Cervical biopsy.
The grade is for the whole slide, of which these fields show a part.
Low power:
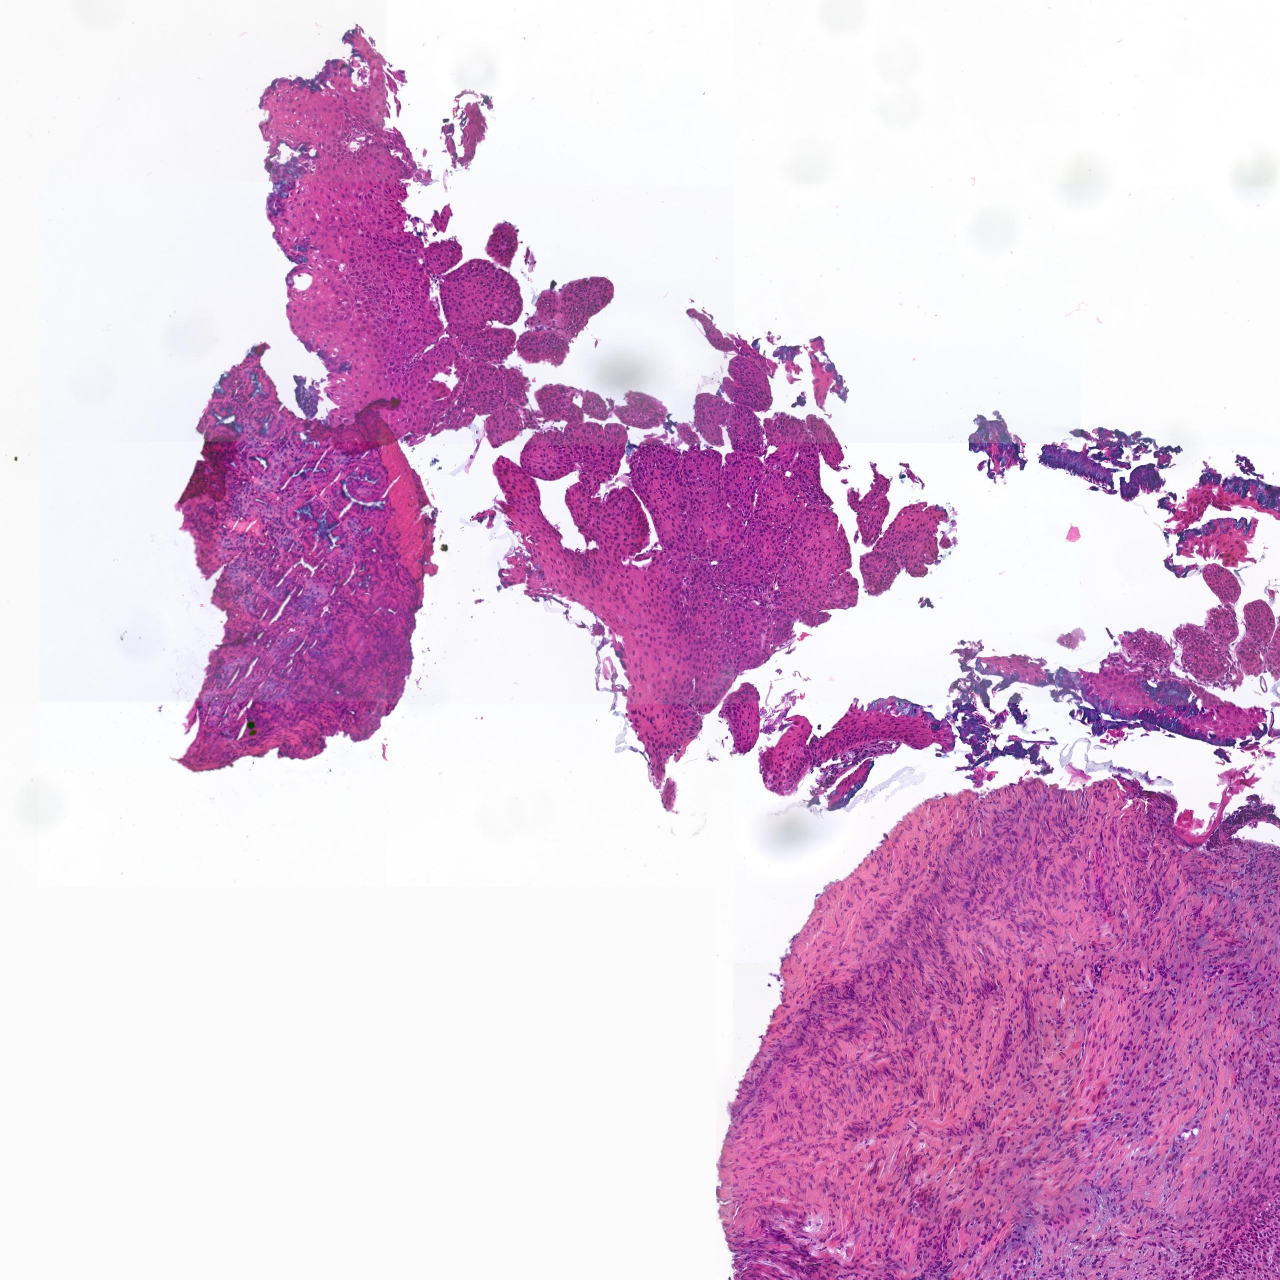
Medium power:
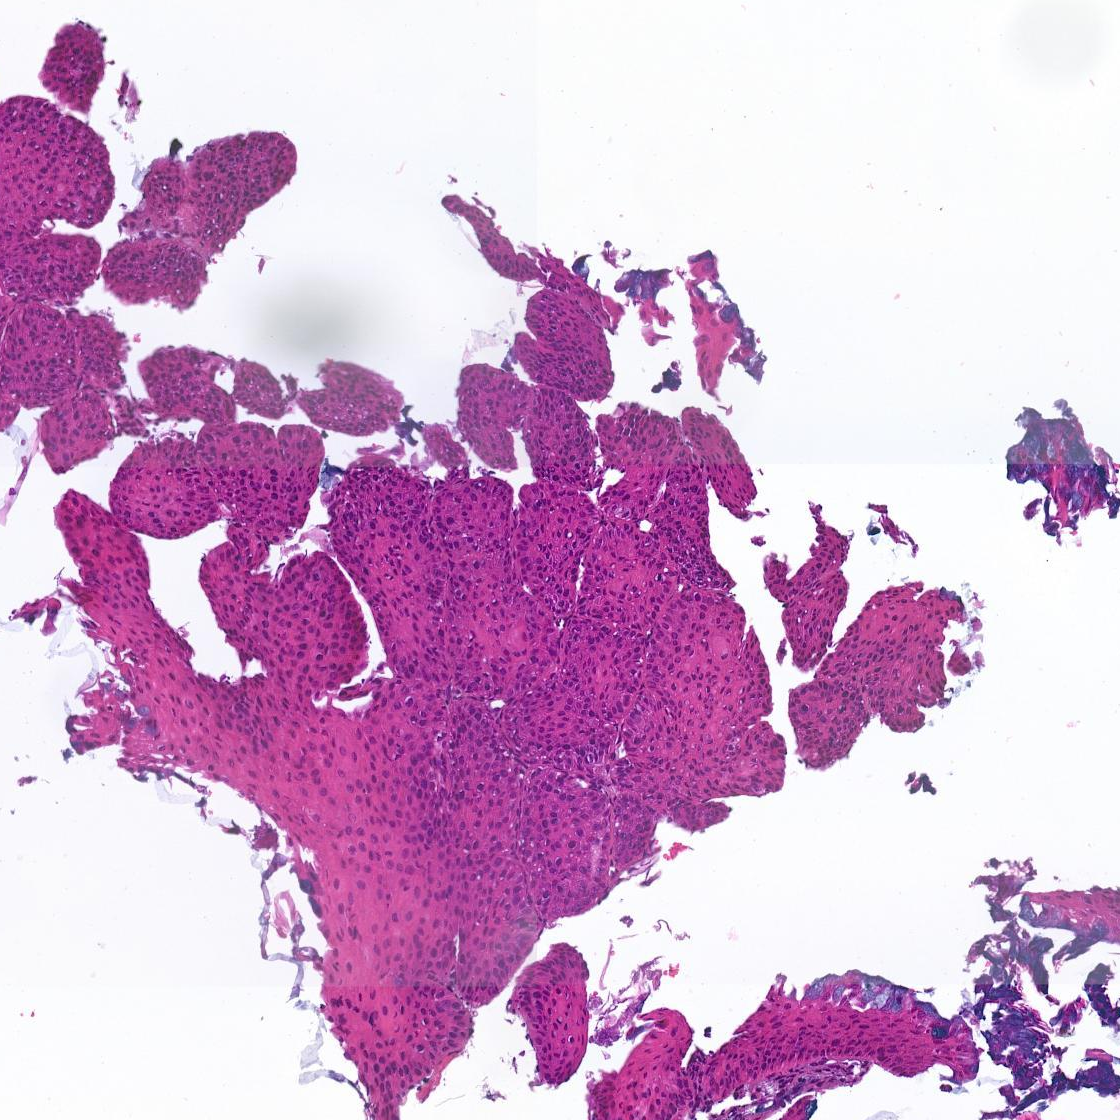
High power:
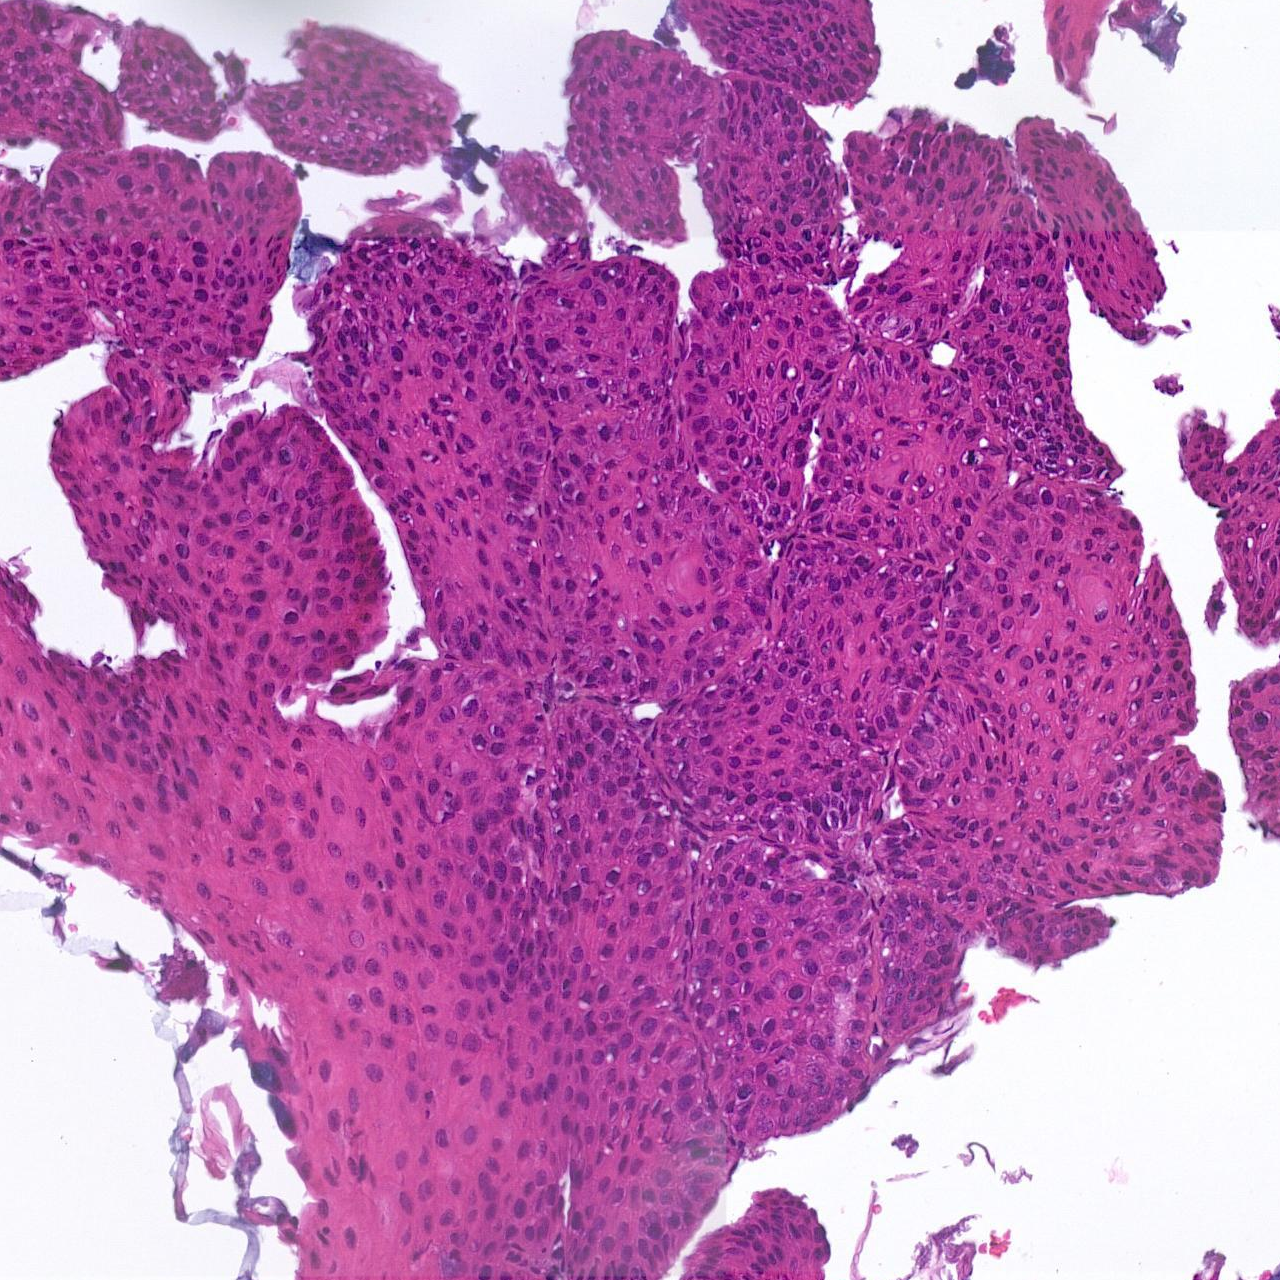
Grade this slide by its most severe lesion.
Slide grade: high-grade squamous intraepithelial lesion.